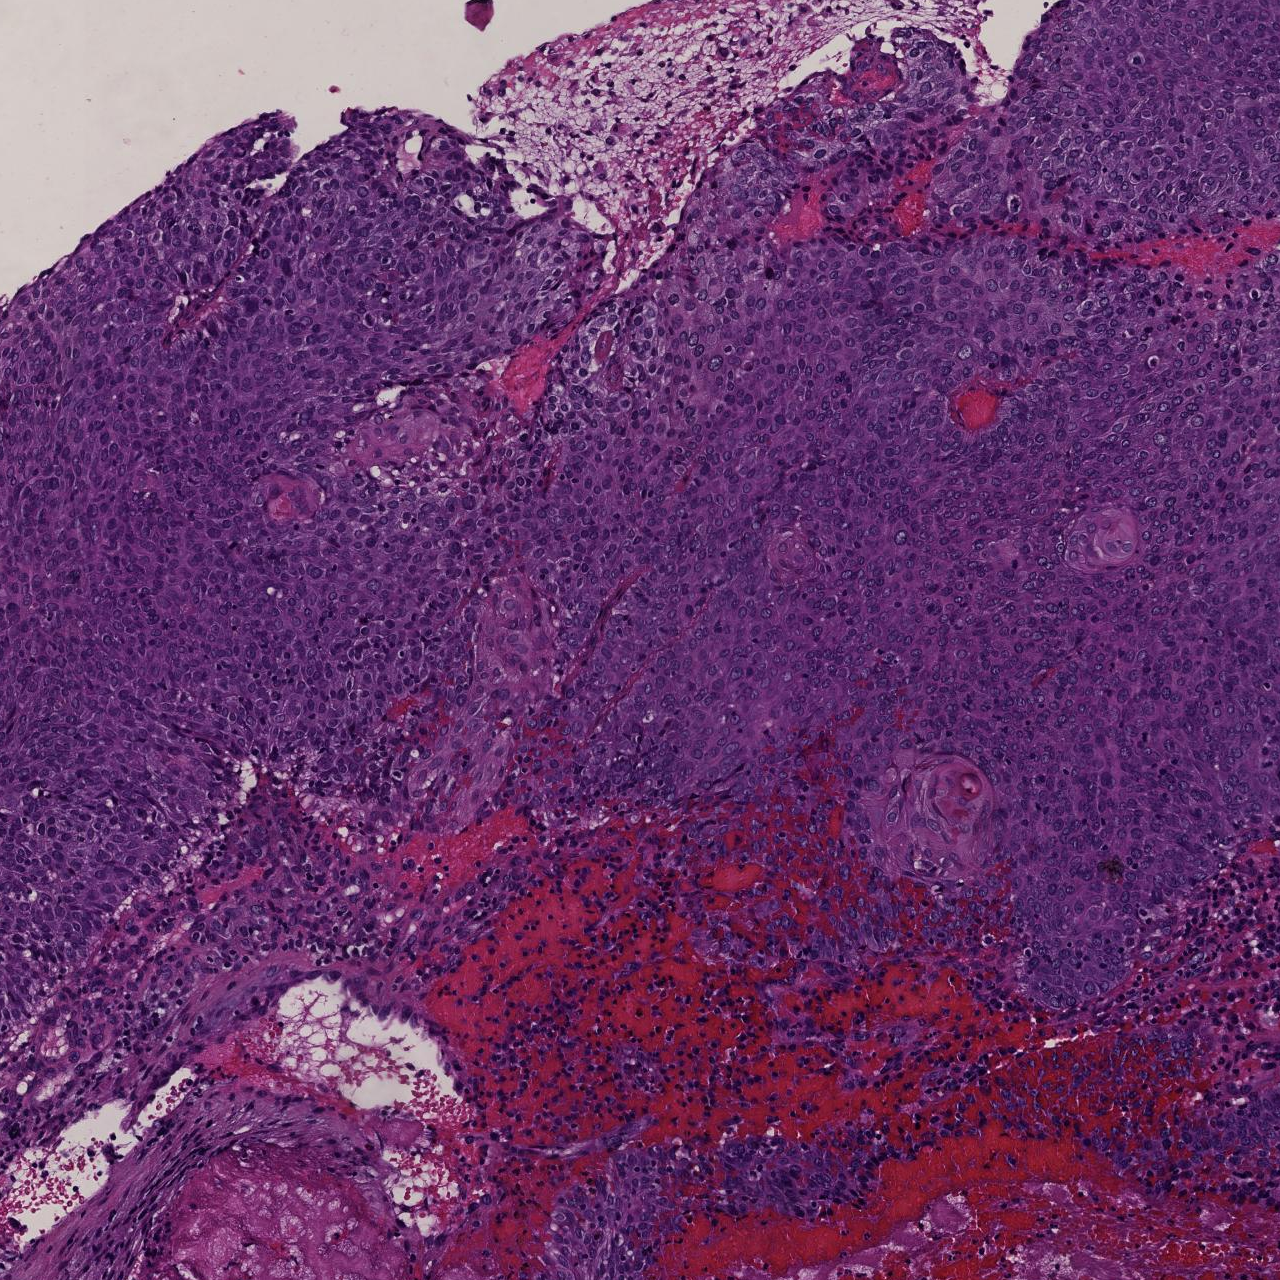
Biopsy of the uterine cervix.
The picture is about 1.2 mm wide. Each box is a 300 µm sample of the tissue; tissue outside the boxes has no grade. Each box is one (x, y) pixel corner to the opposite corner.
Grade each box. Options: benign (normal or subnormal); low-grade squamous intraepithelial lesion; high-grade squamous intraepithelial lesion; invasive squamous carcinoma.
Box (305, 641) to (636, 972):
Invasive squamous carcinoma.
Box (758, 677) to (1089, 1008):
Invasive squamous carcinoma.